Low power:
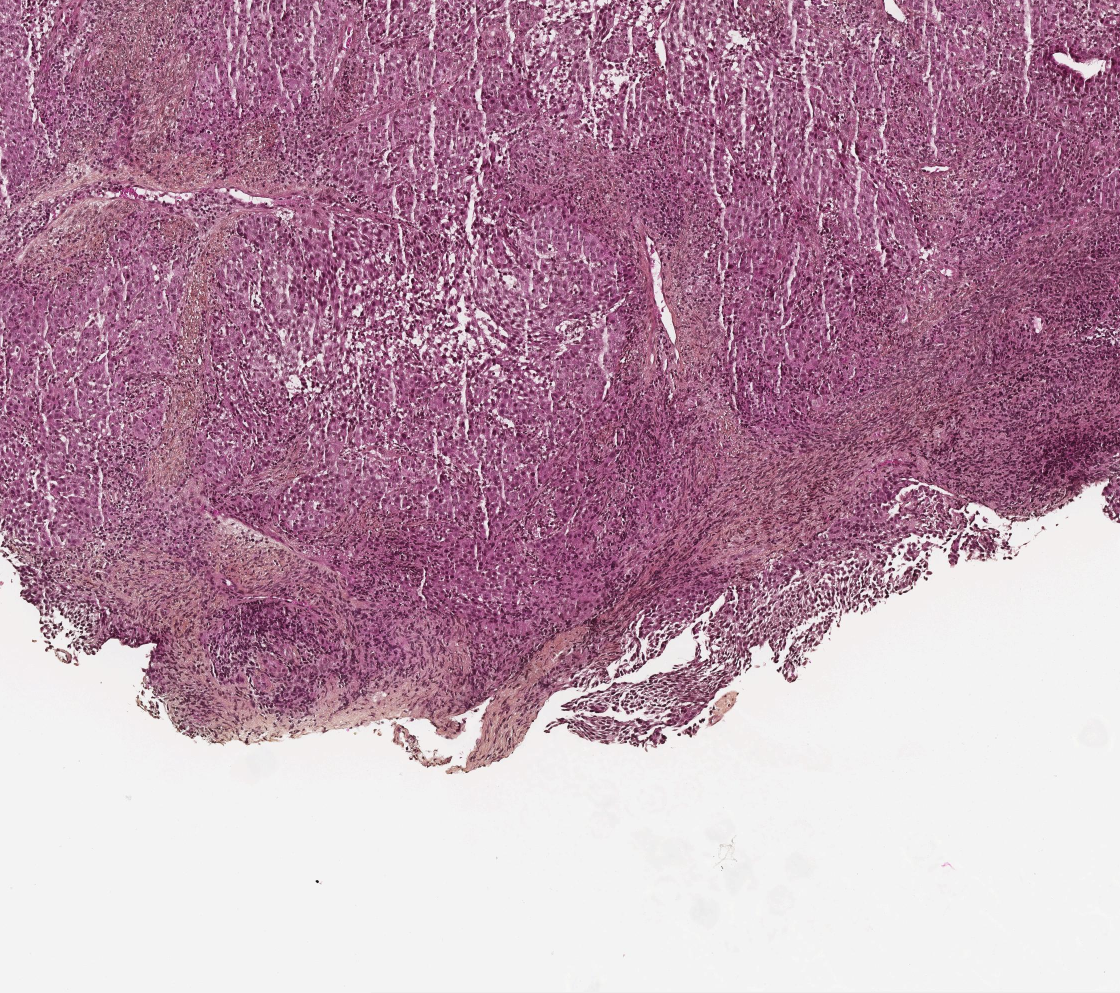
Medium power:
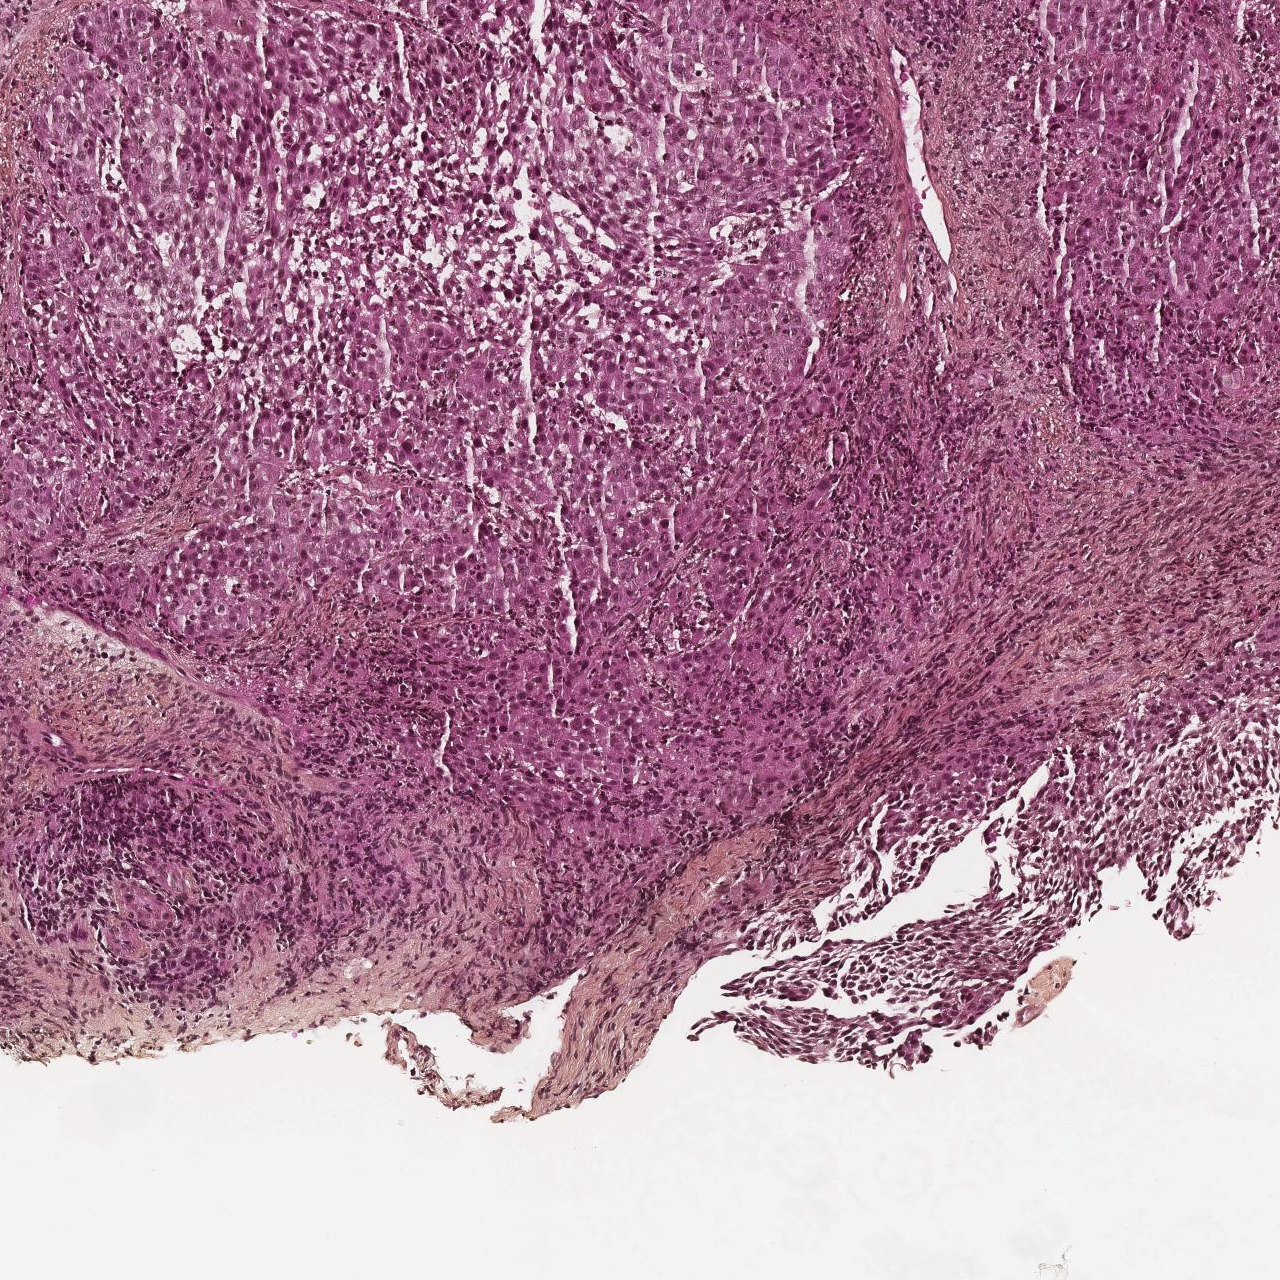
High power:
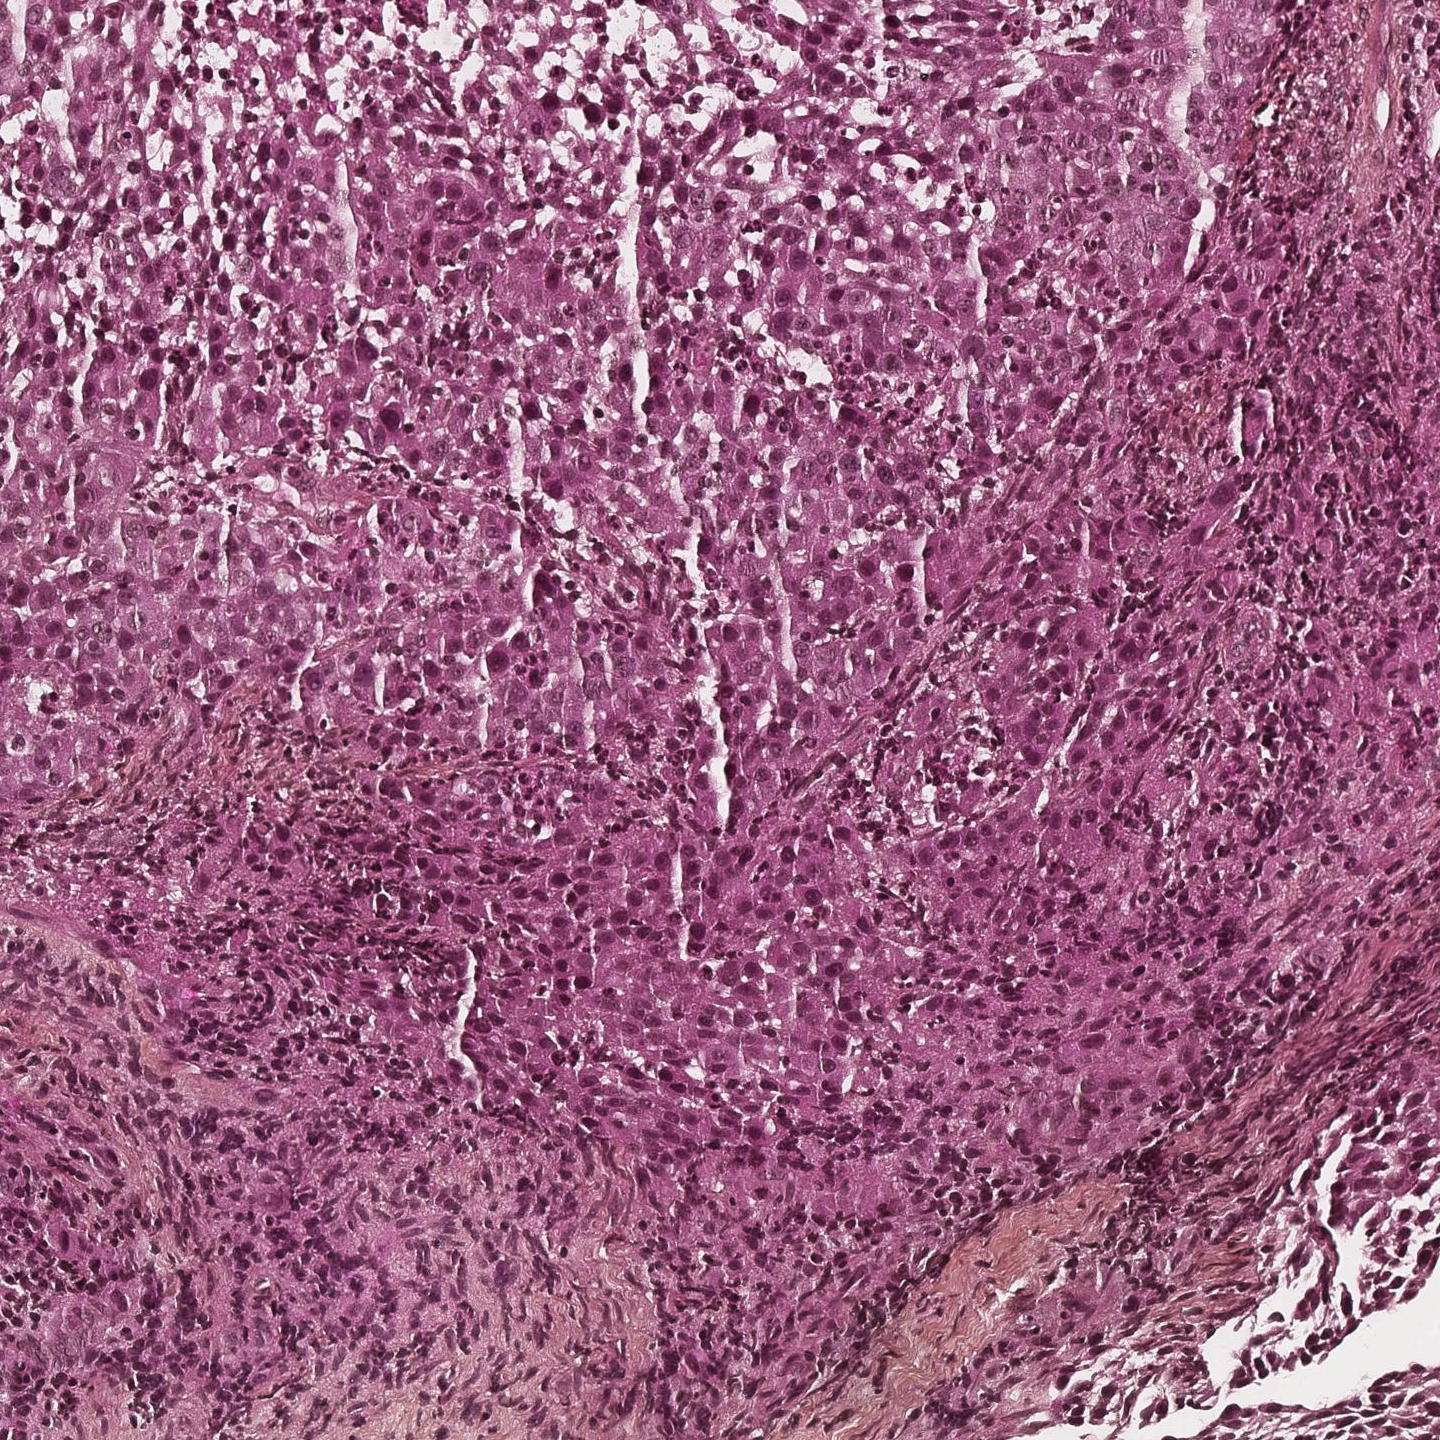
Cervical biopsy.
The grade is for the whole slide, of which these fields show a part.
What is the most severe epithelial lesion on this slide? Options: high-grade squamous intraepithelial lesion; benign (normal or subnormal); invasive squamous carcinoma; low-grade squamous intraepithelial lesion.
Invasive squamous carcinoma.